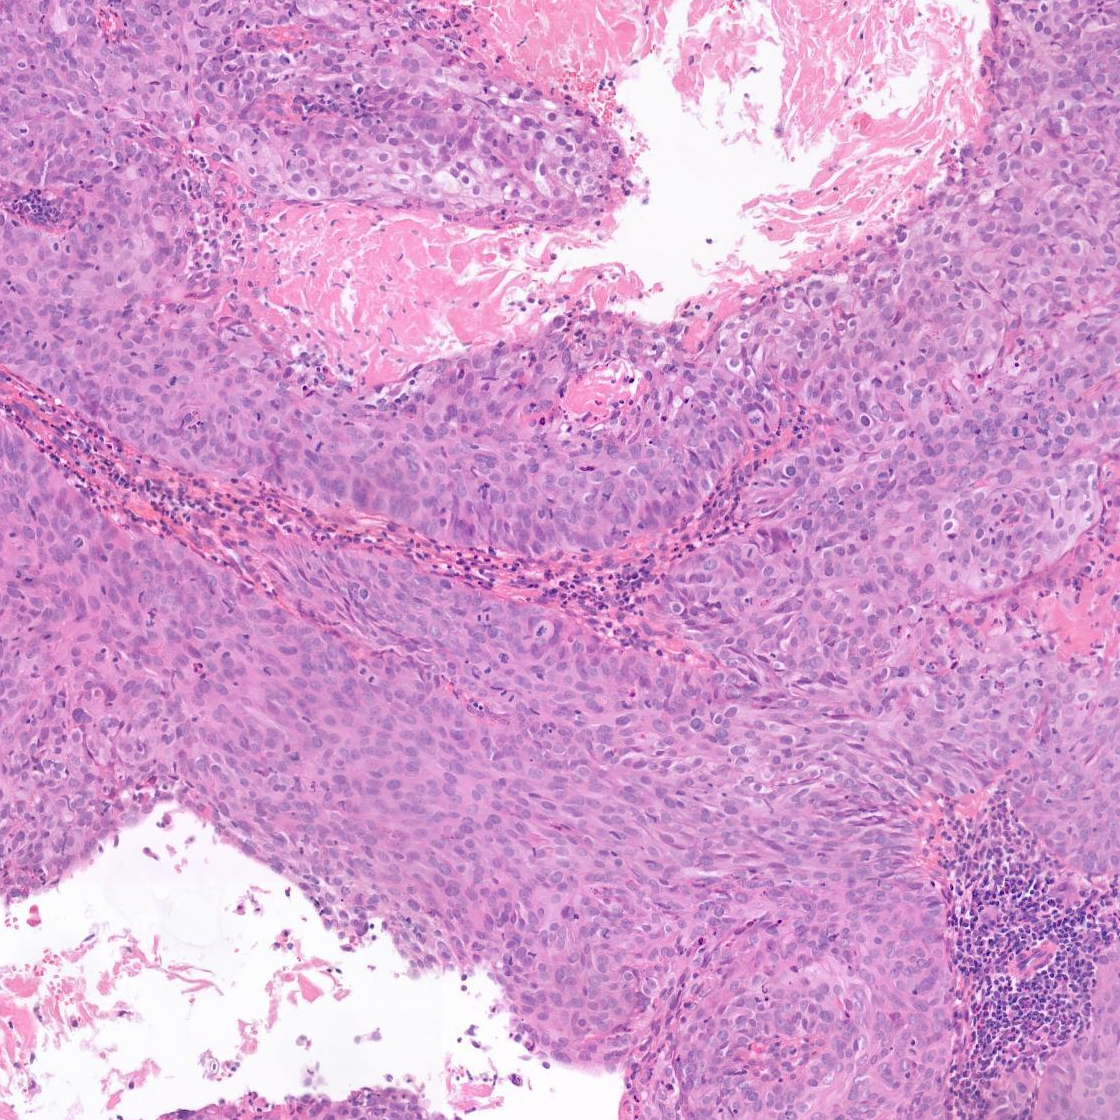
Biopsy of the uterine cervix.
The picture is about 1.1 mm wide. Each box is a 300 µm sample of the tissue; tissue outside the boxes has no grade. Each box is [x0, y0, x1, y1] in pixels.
Invasive cancer (squamous carcinoma): [615, 573, 925, 882]